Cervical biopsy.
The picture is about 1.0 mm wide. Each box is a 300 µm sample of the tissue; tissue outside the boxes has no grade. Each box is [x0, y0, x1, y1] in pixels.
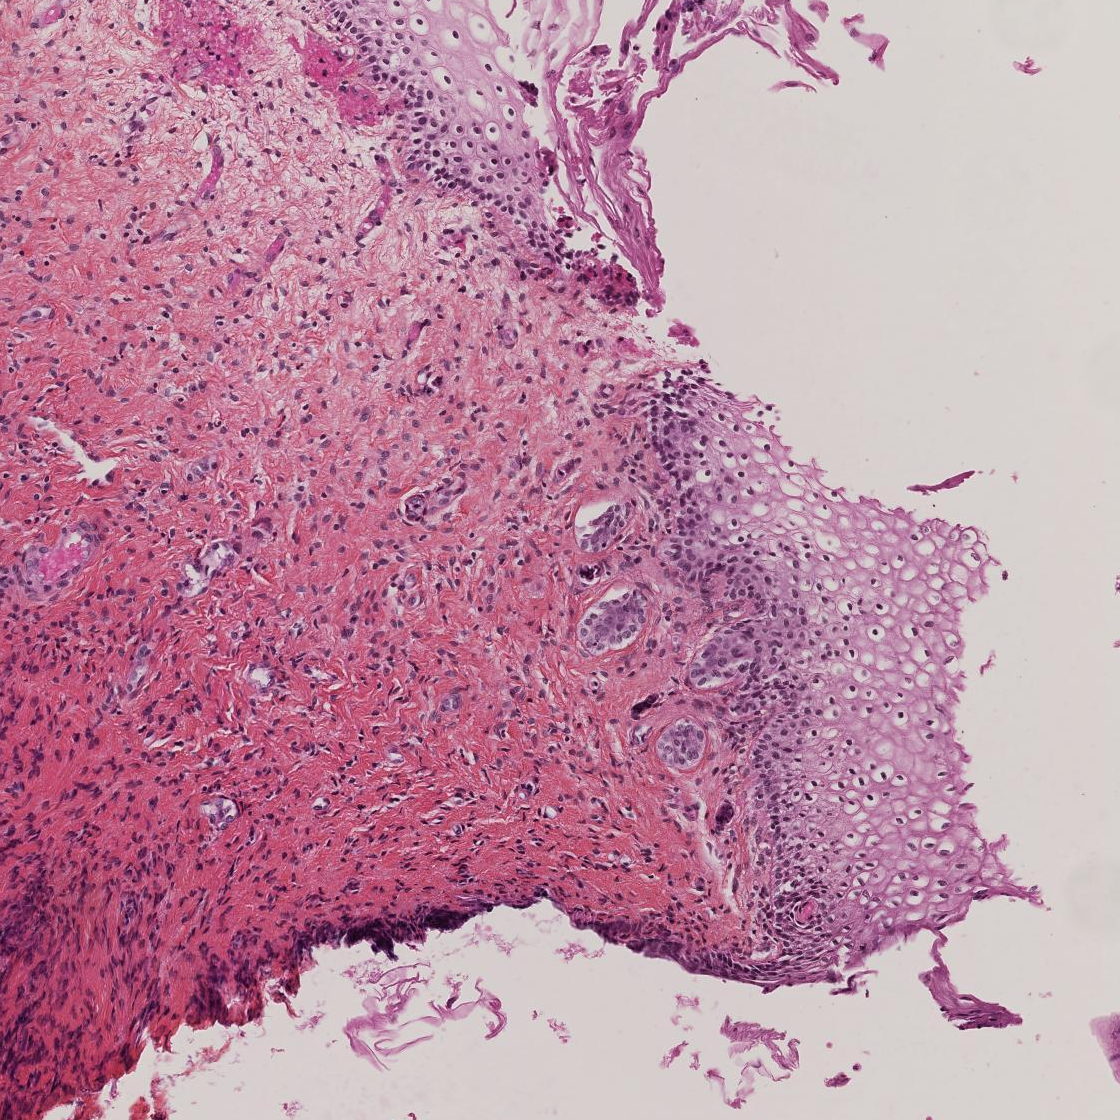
Benign: [573, 543, 904, 874]